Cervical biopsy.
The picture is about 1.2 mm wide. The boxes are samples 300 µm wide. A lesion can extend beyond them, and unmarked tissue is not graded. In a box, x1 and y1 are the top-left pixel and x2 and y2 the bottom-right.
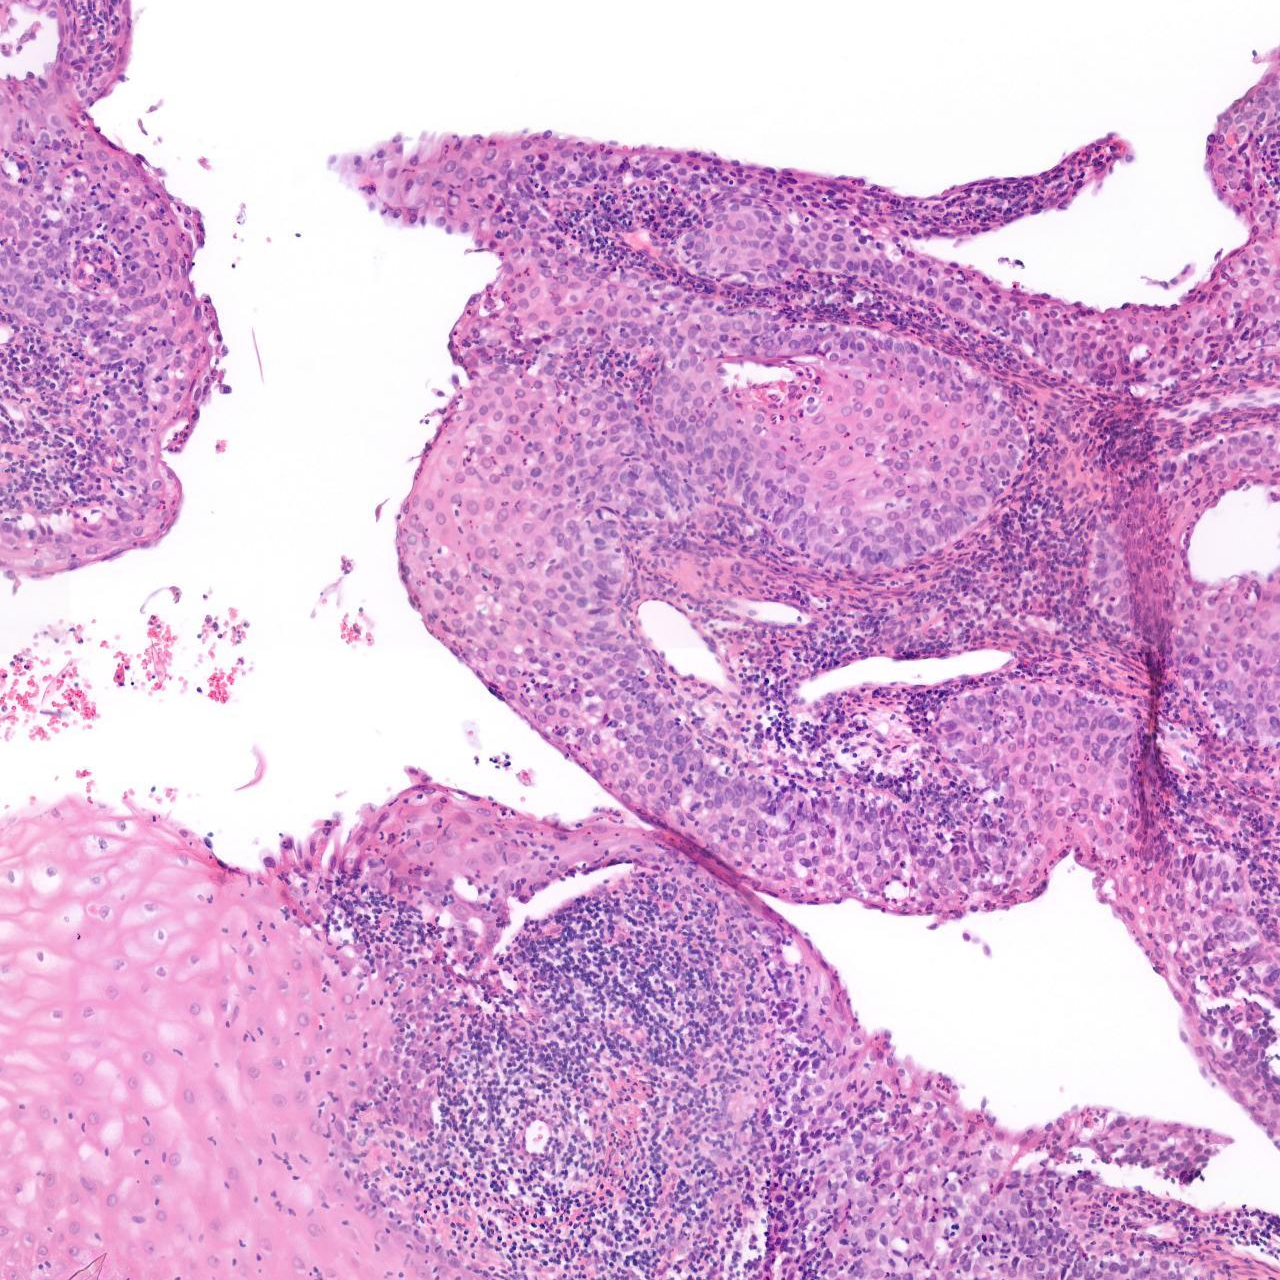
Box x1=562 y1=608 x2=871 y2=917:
HSIL (high-grade squamous intraepithelial lesion).